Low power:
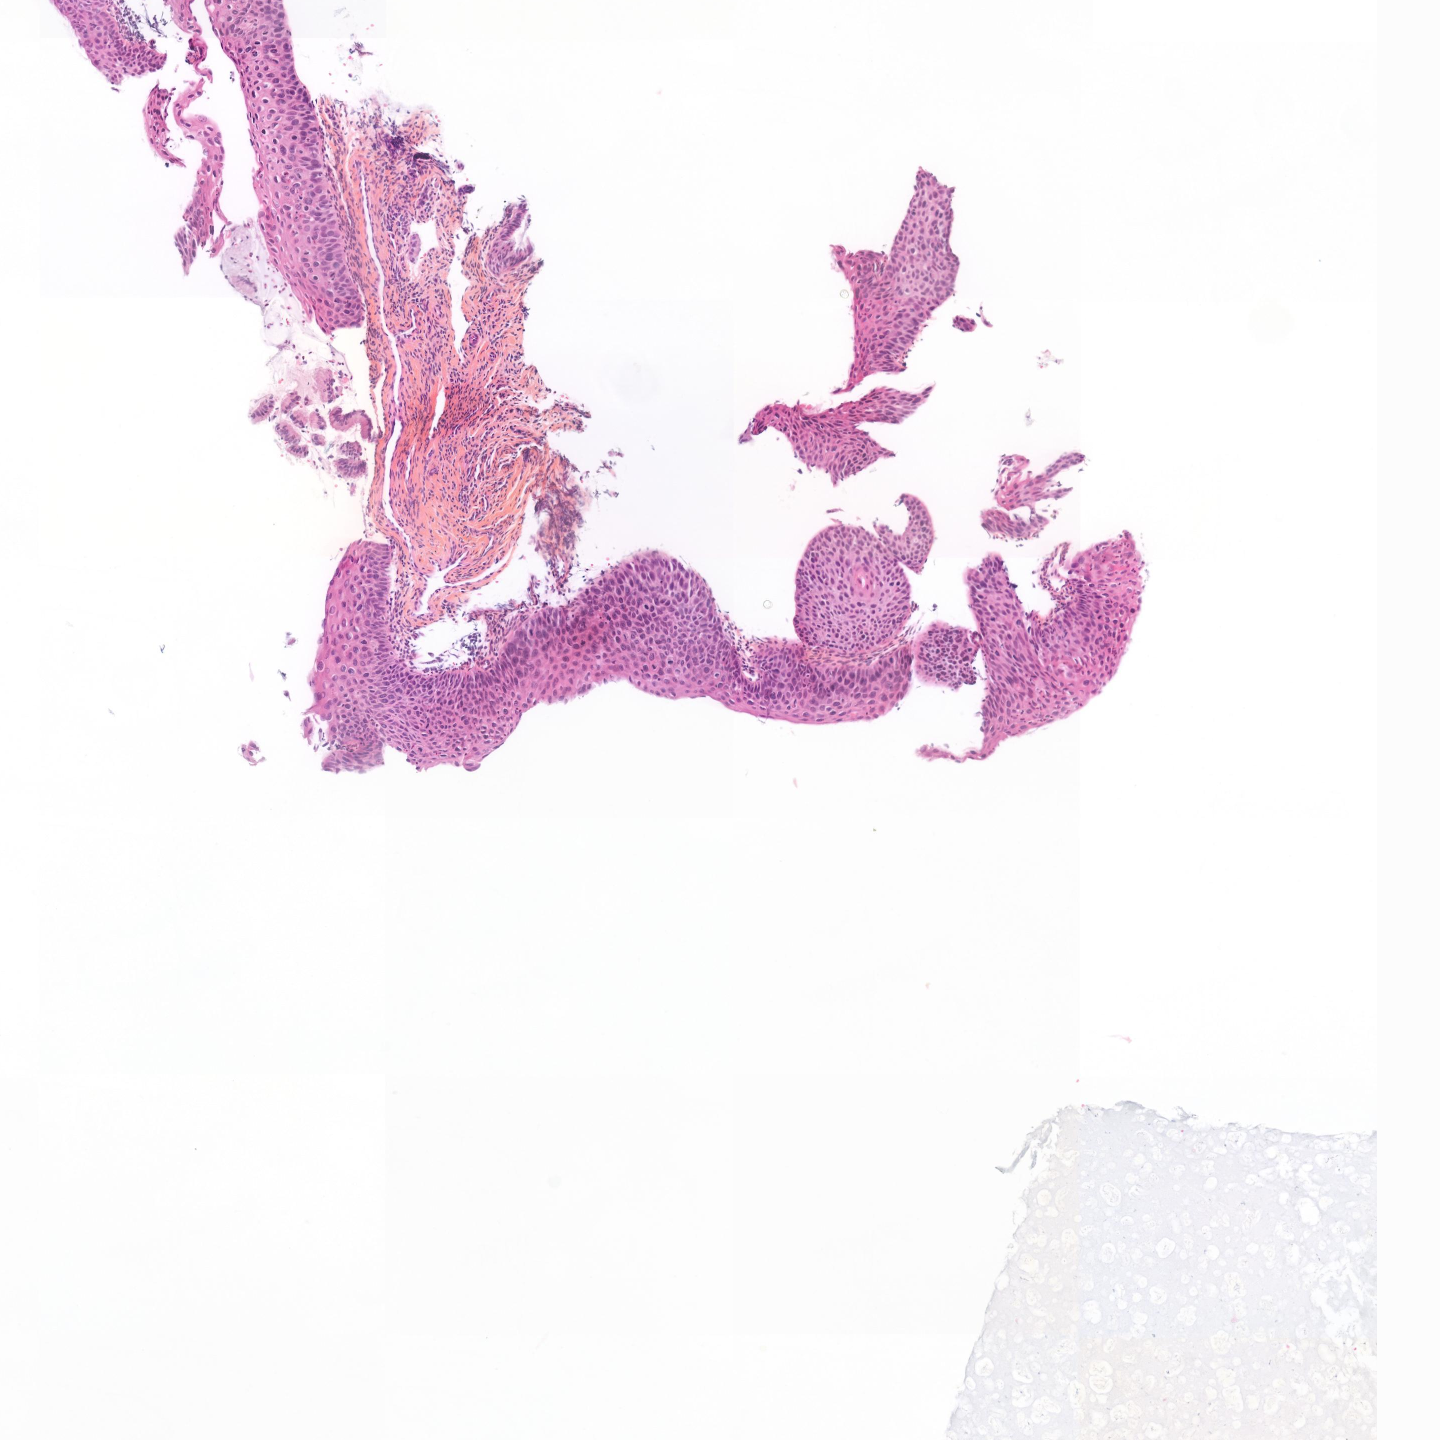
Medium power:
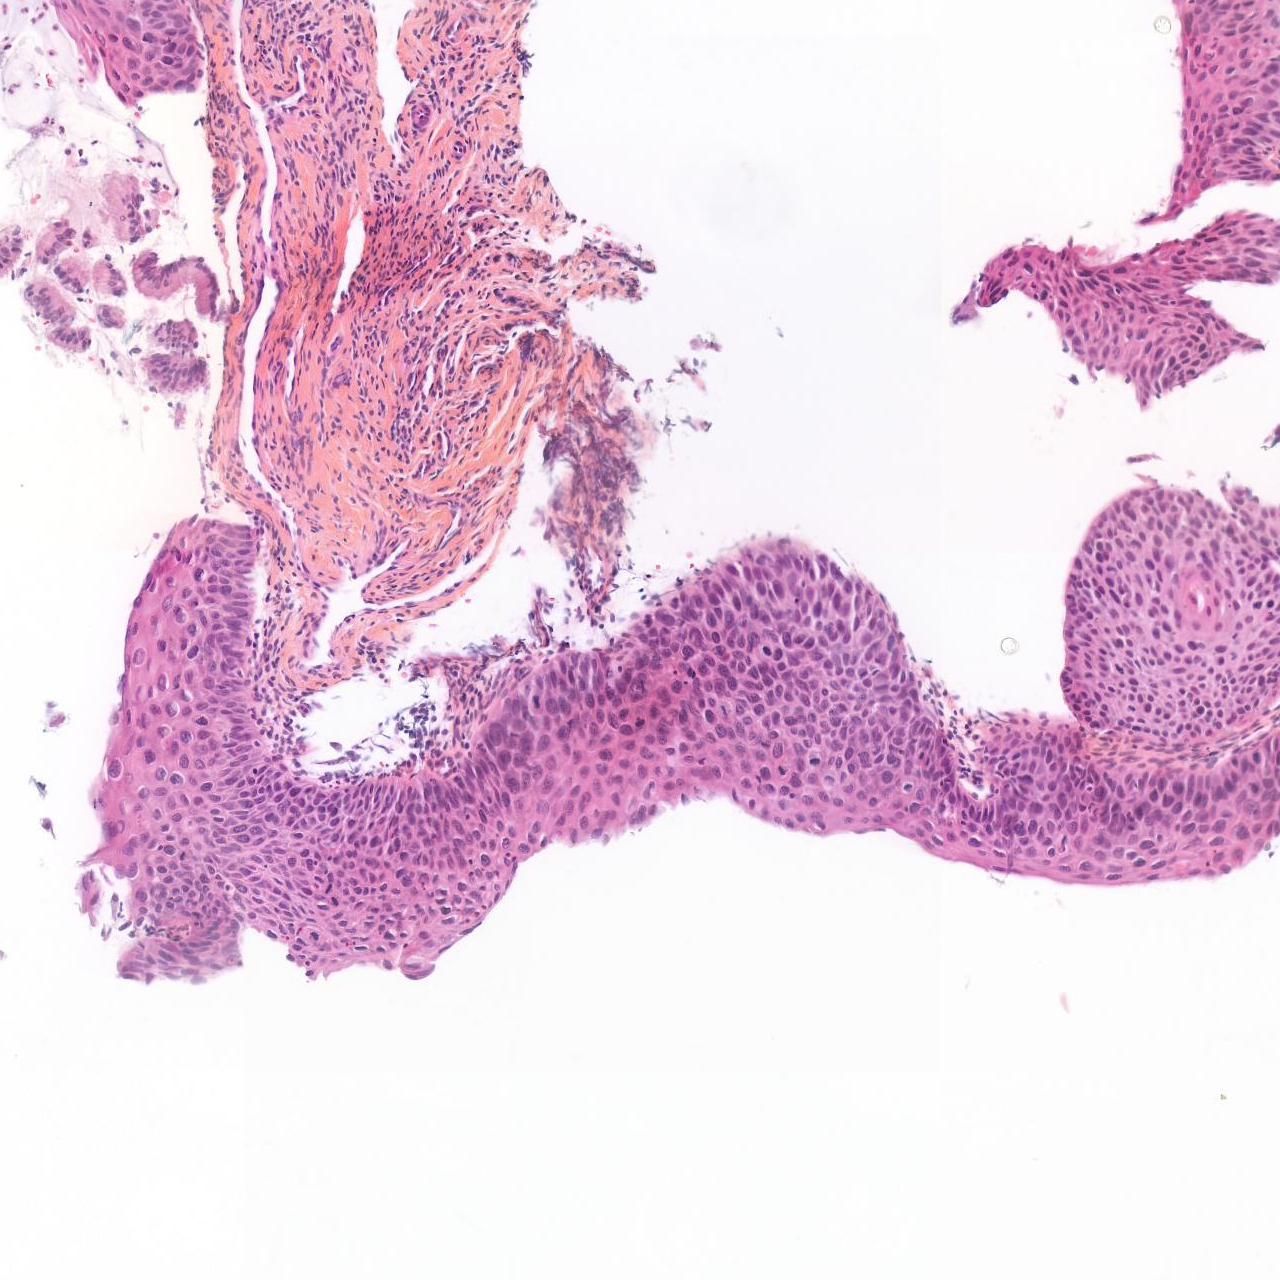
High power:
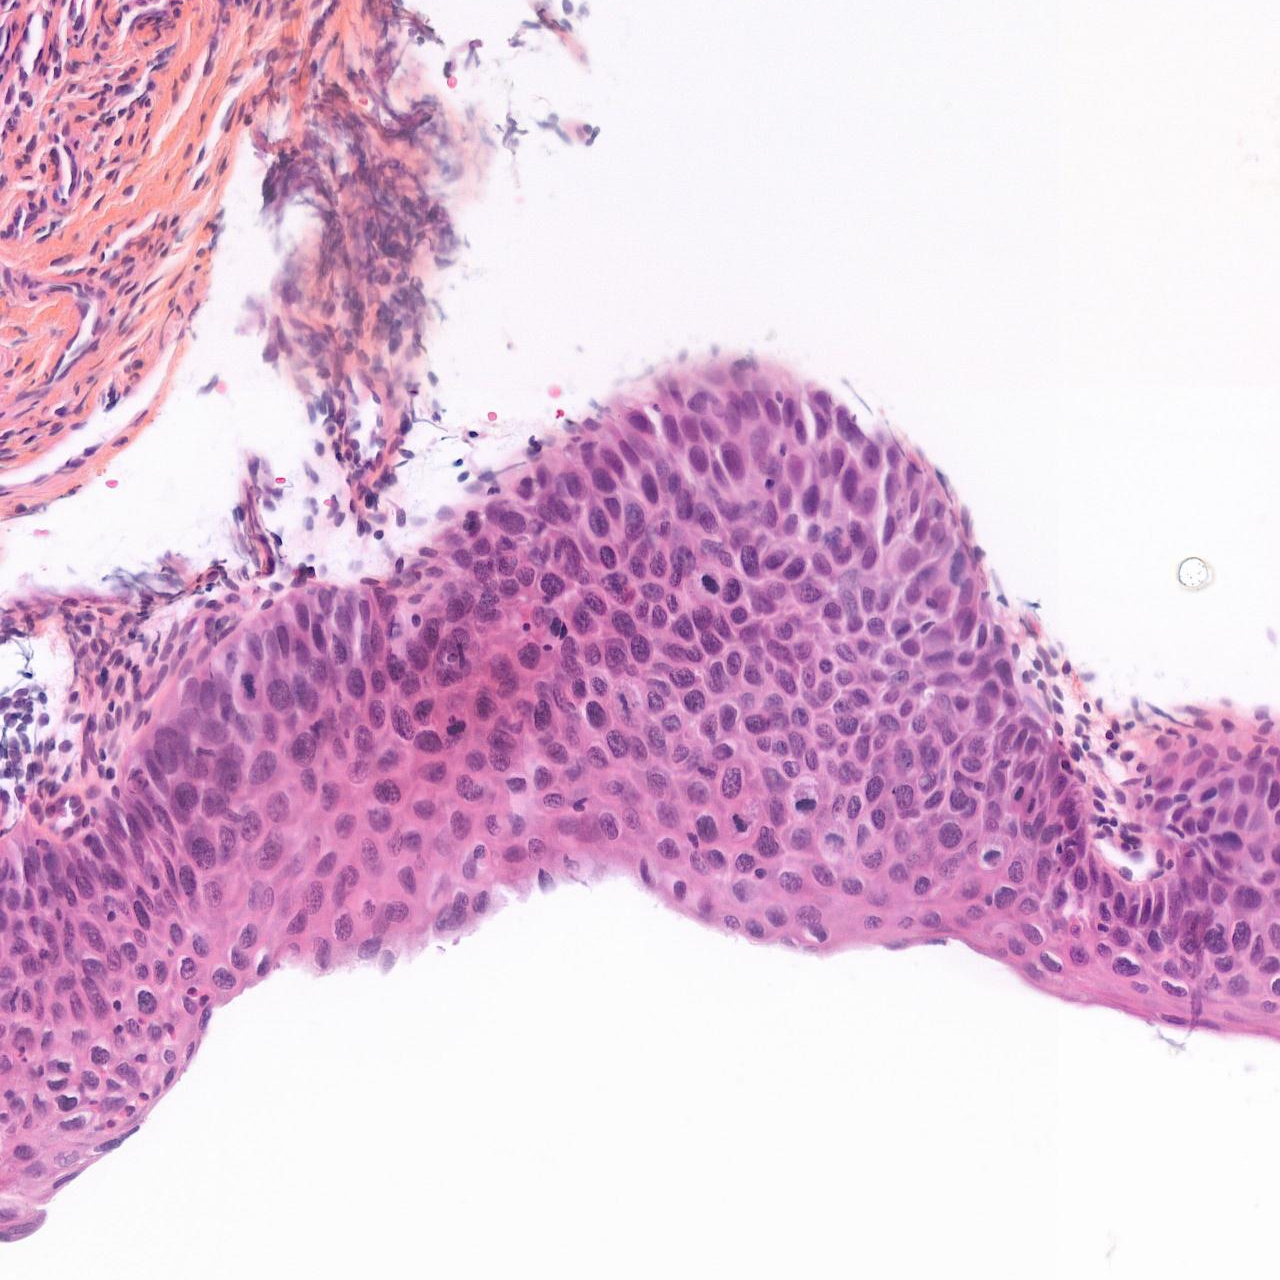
Biopsy of the uterine cervix.
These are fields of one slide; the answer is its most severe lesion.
Most severe finding on the slide: high-grade squamous intraepithelial lesion.